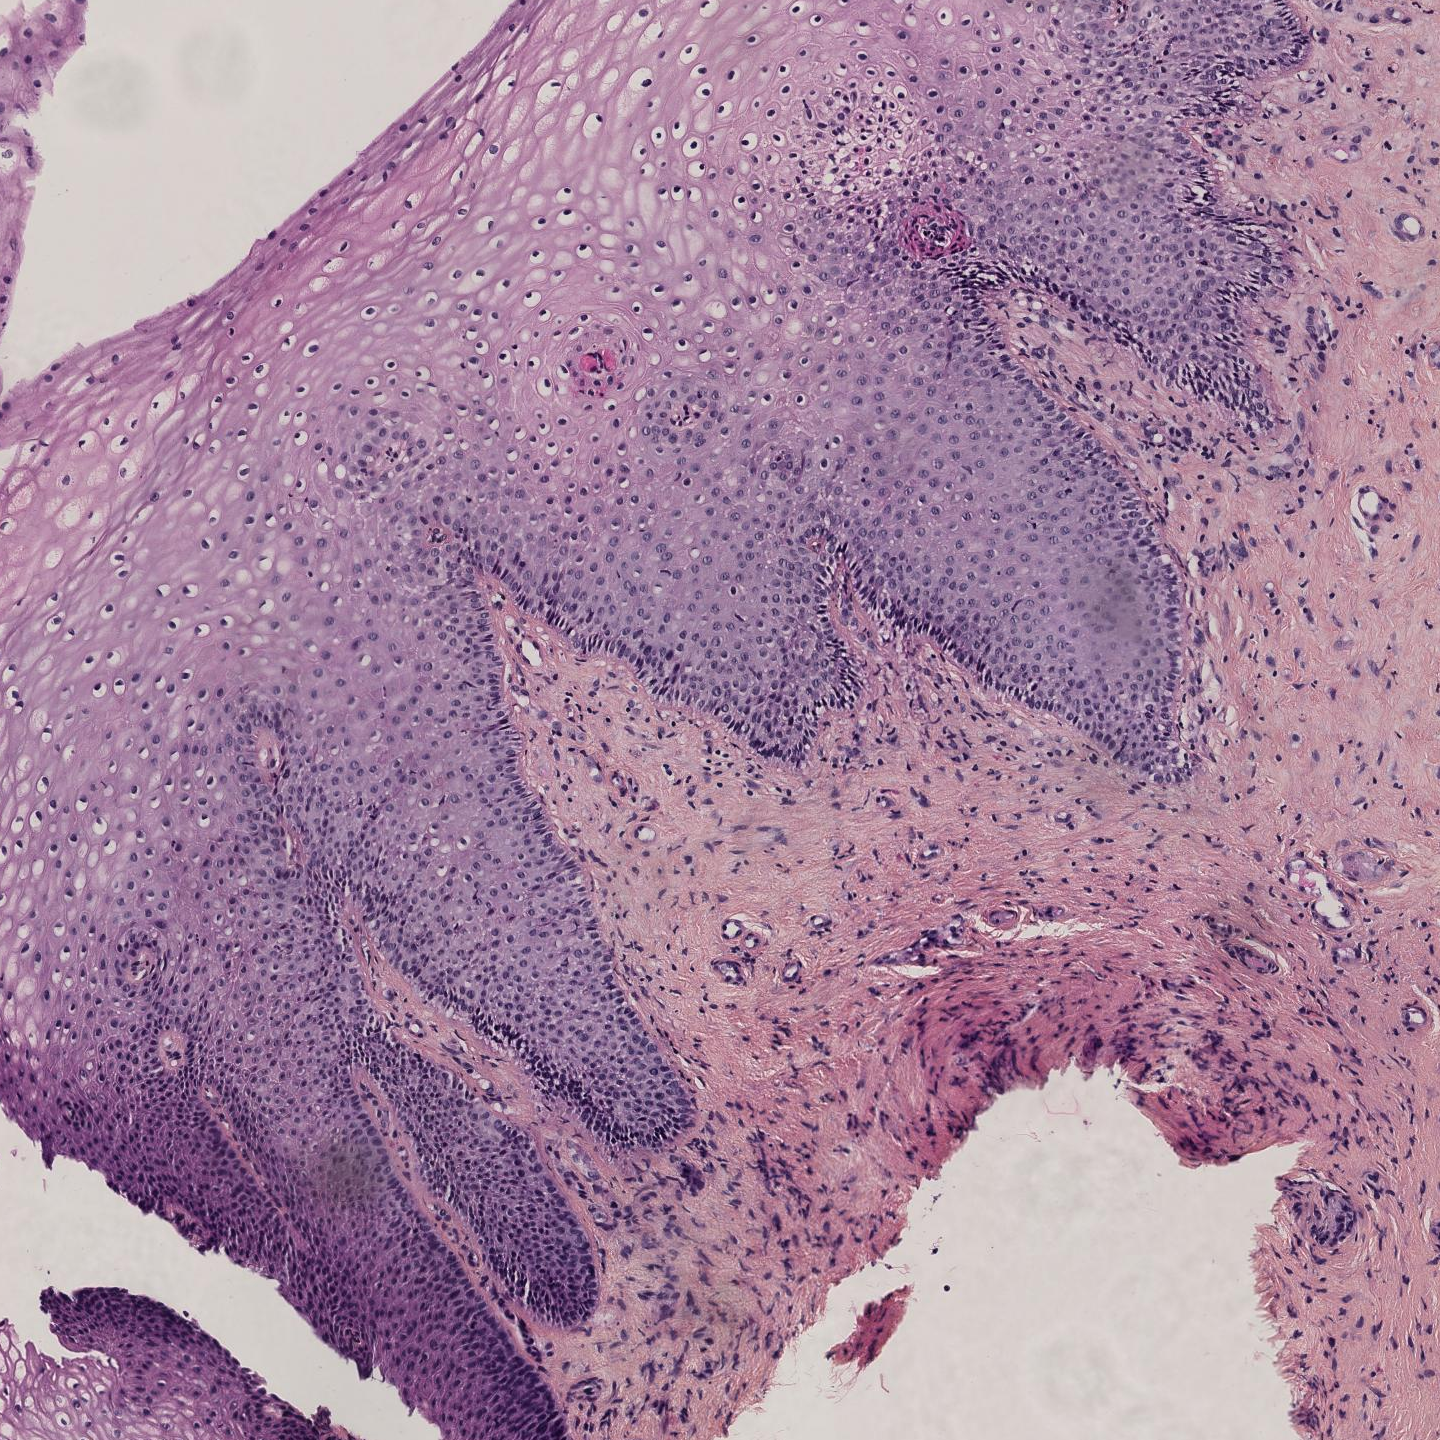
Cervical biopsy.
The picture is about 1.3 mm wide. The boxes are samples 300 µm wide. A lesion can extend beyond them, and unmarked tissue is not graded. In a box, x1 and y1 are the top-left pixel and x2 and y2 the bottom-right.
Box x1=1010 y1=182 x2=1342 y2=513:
Benign (normal or subnormal).
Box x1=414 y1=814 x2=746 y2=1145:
Benign (normal or subnormal).
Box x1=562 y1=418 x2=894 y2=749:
Benign (normal or subnormal).